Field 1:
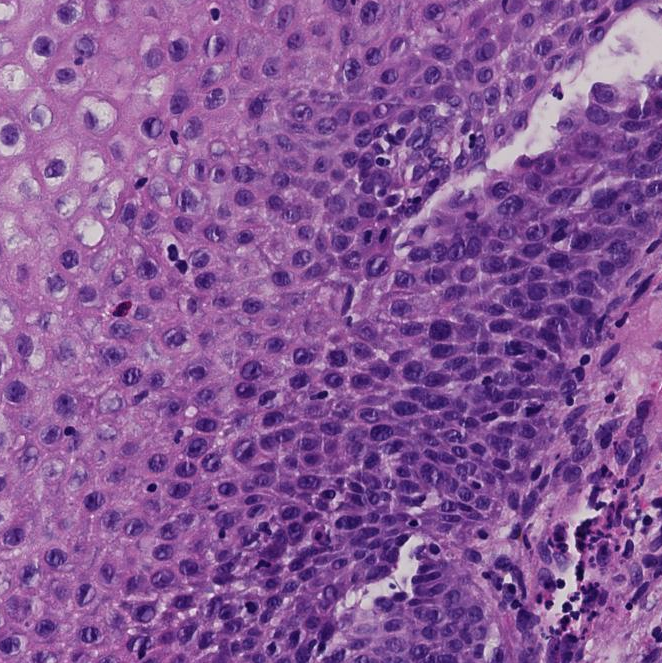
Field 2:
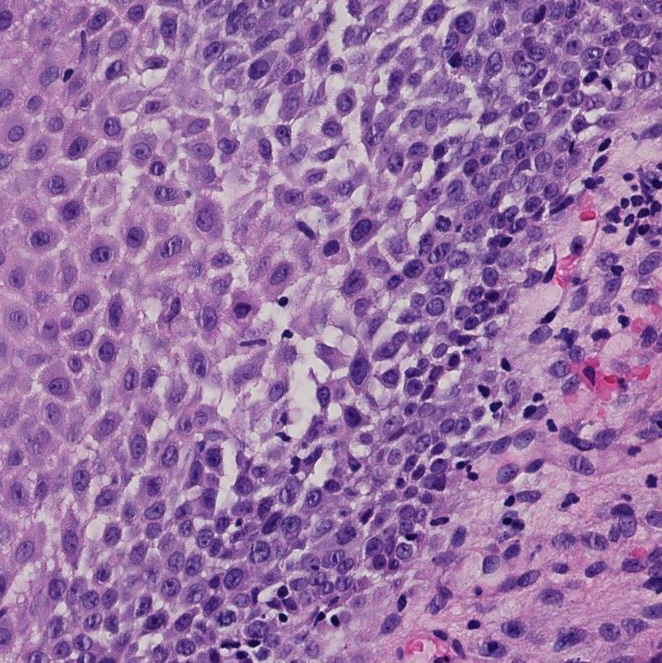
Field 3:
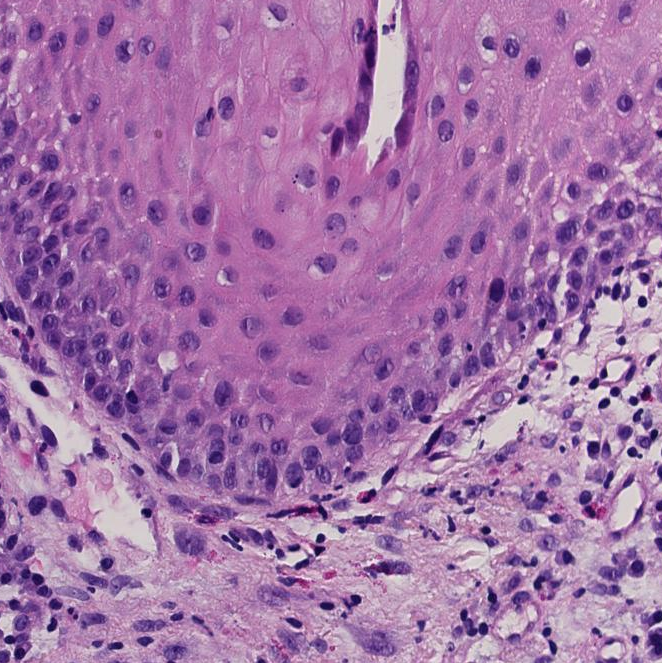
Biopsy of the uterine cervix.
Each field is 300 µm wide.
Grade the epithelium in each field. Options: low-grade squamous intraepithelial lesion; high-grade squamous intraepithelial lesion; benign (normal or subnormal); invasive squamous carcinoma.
Field 1: benign (normal or subnormal).
Field 2: benign (normal or subnormal).
Field 3: benign (normal or subnormal).